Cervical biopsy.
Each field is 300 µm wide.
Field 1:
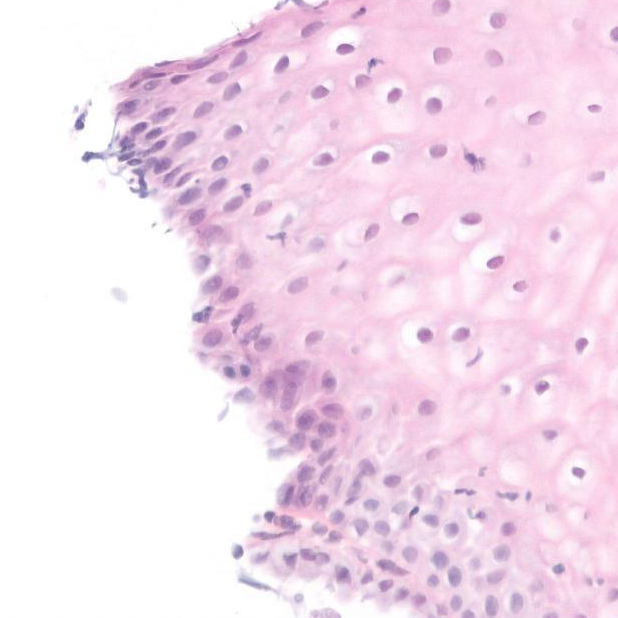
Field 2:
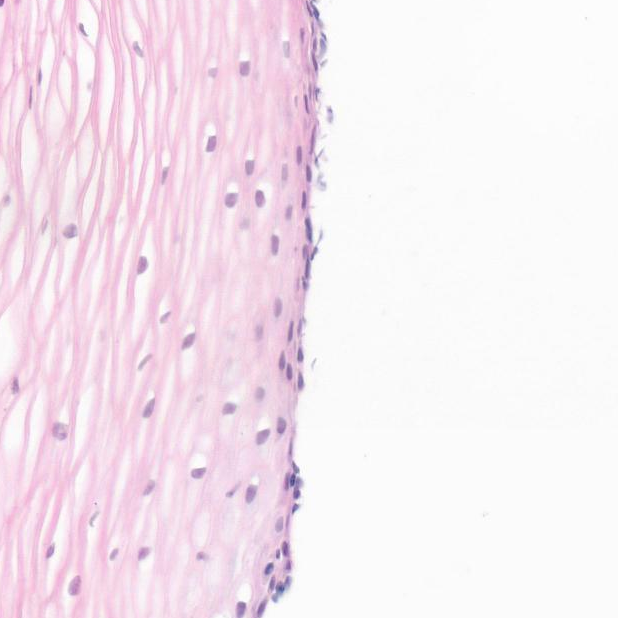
Field 1: benign.
Field 2: benign.